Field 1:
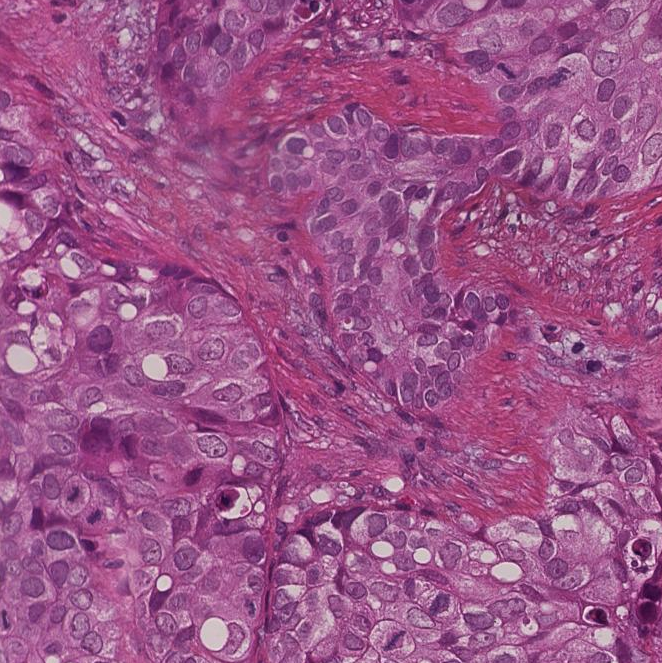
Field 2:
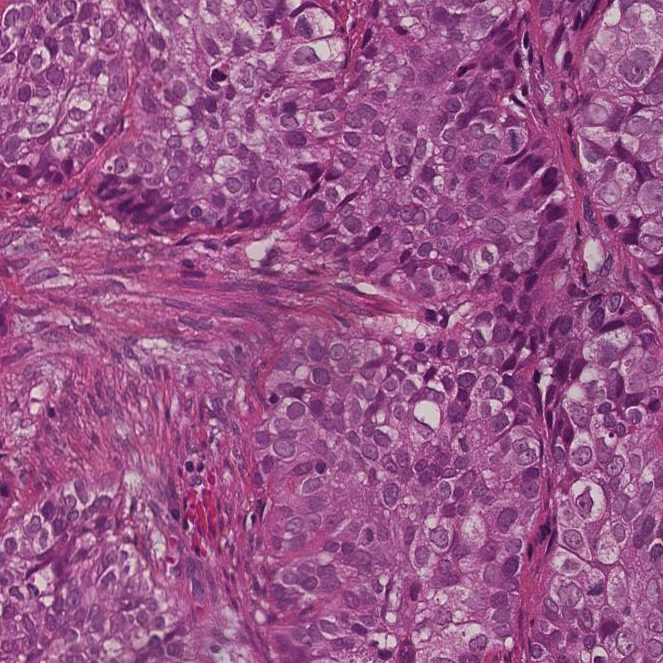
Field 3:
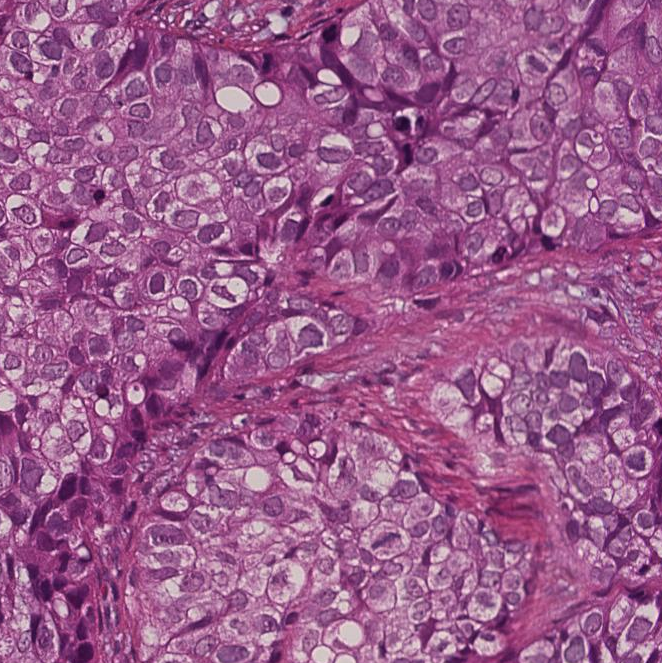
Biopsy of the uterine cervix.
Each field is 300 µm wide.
Field 1: invasive cancer (squamous carcinoma).
Field 2: invasive cancer (squamous carcinoma).
Field 3: invasive cancer (squamous carcinoma).